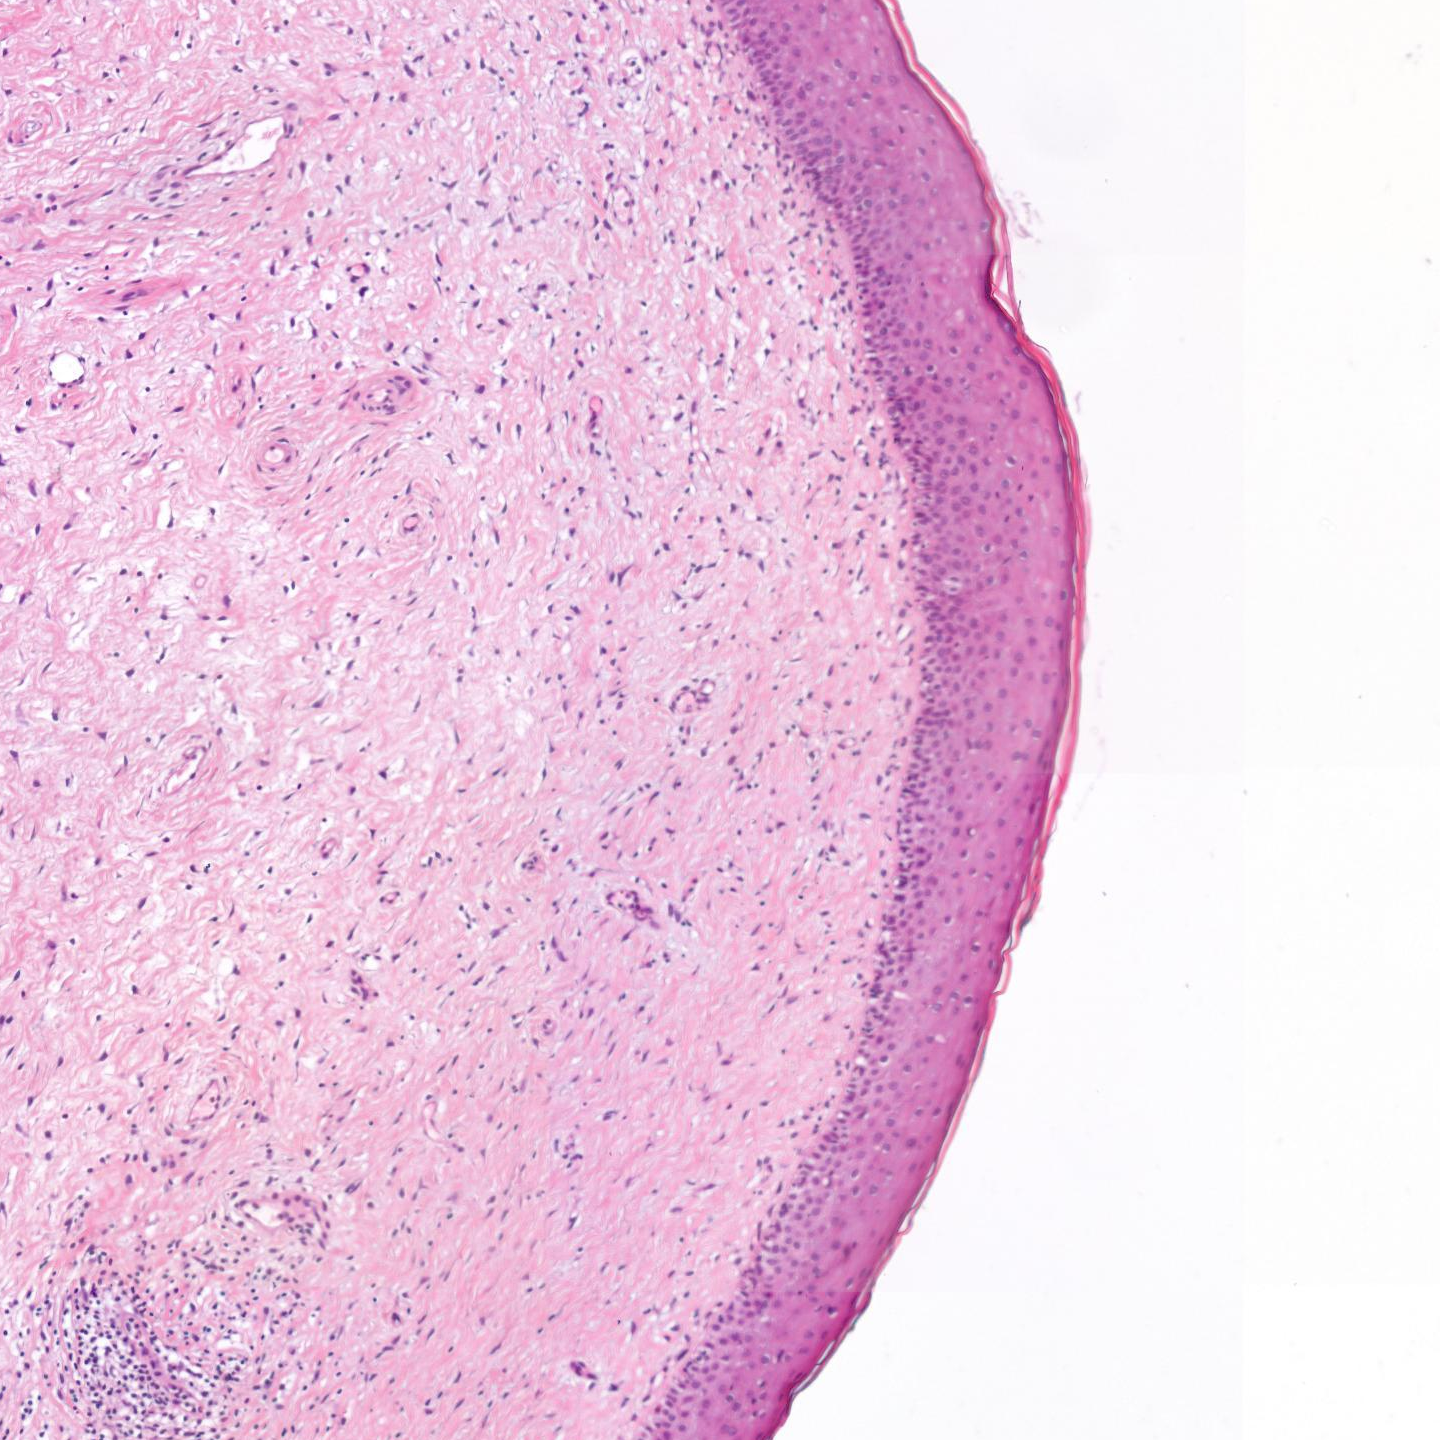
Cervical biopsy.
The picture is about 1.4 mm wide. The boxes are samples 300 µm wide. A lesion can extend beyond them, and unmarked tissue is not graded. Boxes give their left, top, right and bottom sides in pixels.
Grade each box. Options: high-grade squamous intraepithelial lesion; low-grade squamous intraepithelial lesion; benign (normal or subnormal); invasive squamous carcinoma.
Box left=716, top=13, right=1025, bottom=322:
Benign (normal or subnormal).
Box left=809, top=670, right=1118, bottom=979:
Benign (normal or subnormal).
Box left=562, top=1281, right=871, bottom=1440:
Benign (normal or subnormal).